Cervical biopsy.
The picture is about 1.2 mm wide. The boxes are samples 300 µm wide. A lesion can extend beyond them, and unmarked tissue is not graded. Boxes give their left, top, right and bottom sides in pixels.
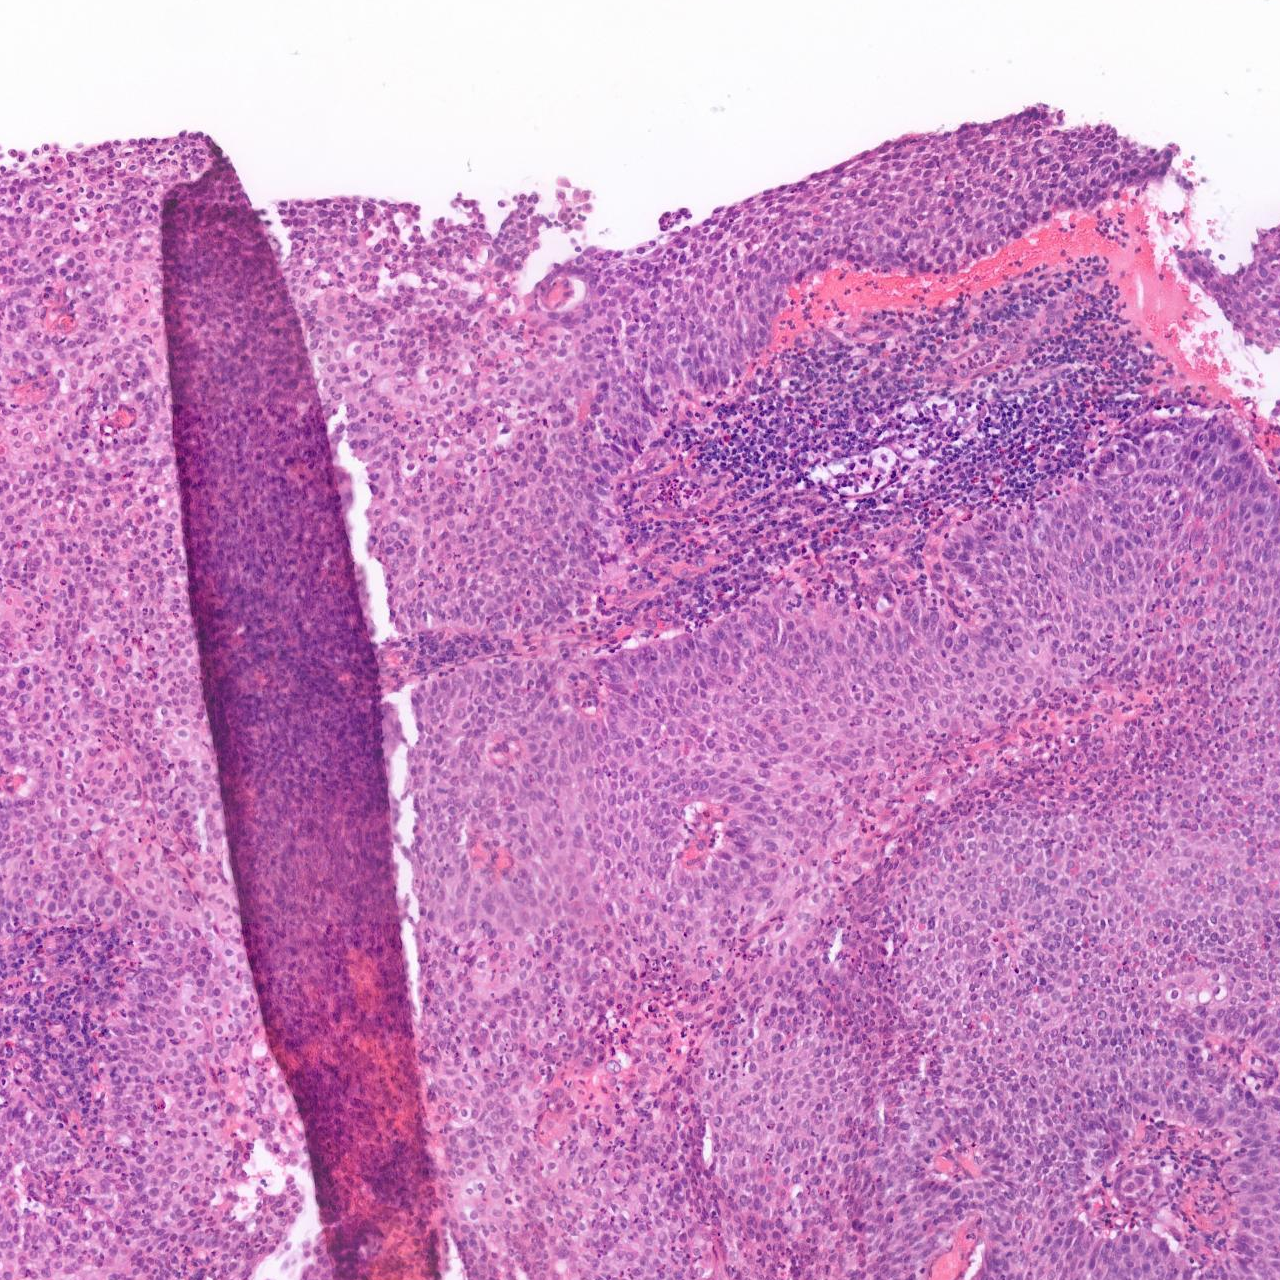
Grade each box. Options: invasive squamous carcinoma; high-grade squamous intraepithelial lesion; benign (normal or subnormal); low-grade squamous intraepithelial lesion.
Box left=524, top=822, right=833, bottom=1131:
Invasive squamous carcinoma.